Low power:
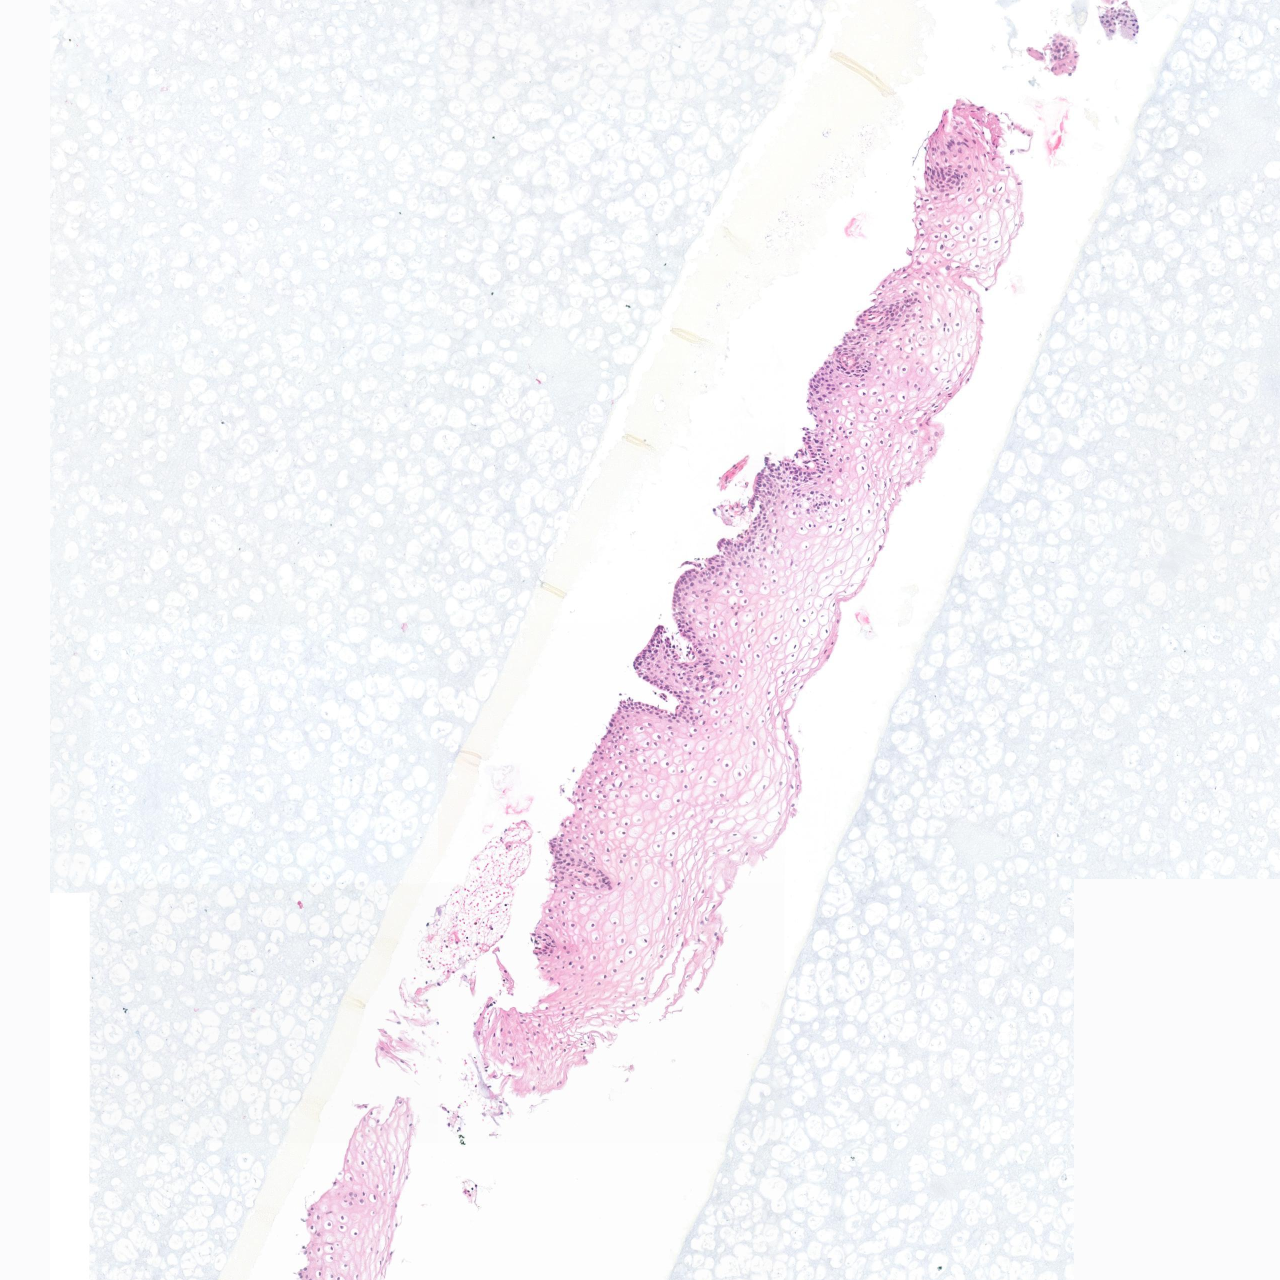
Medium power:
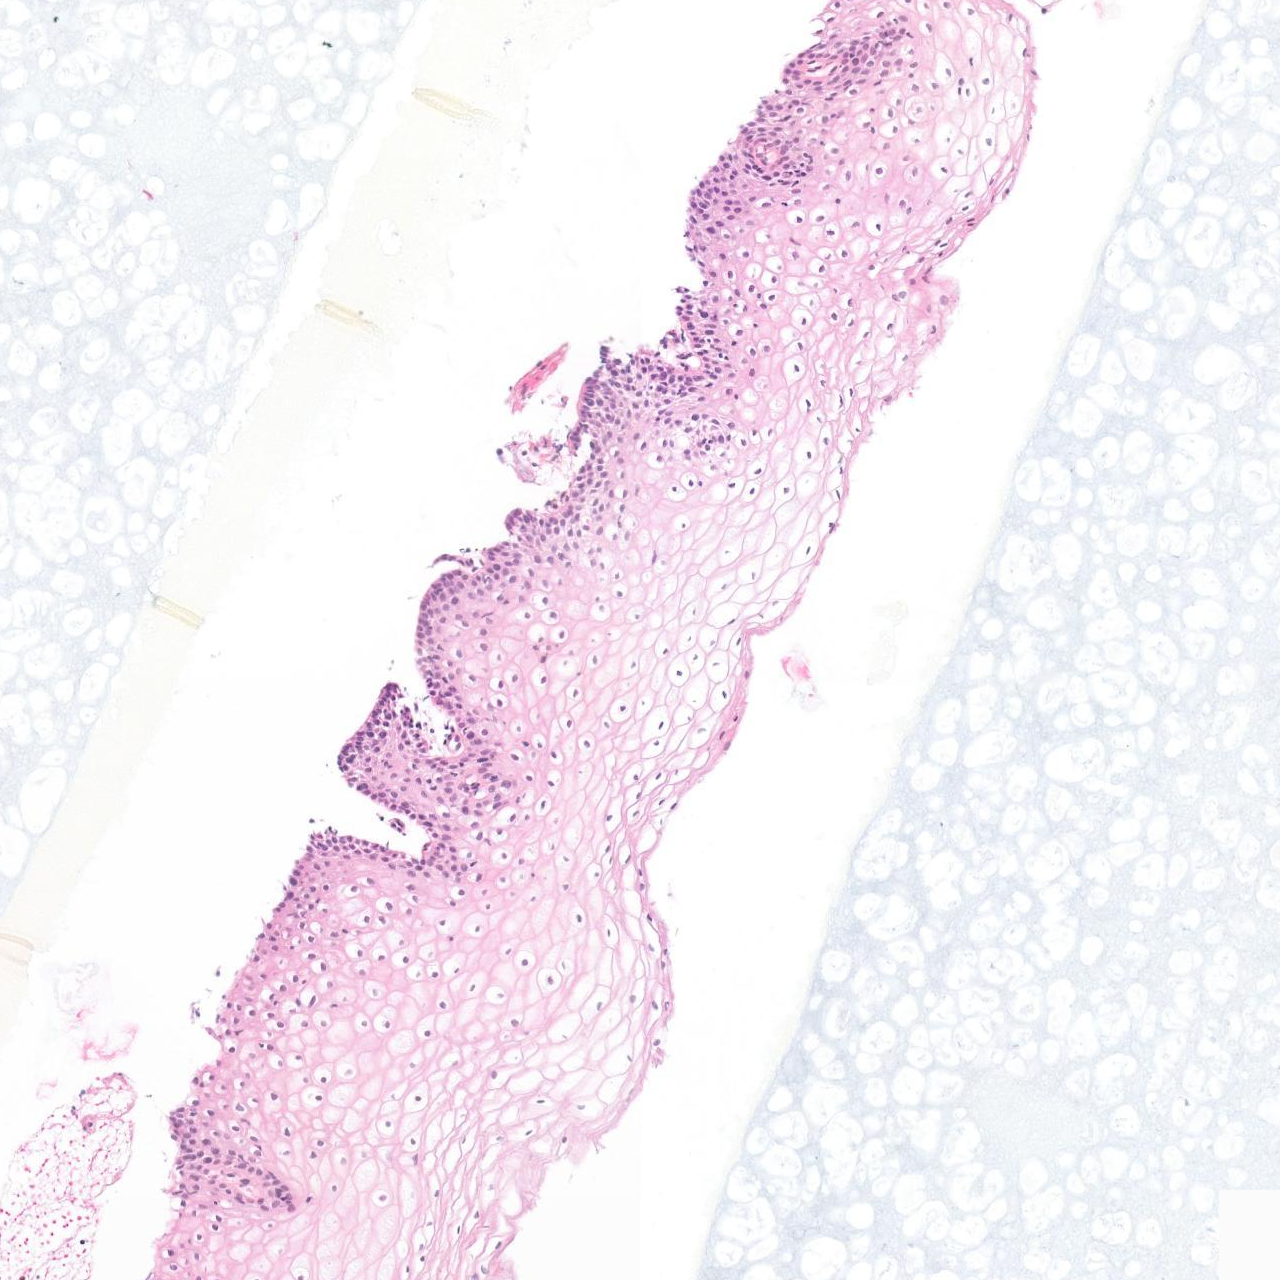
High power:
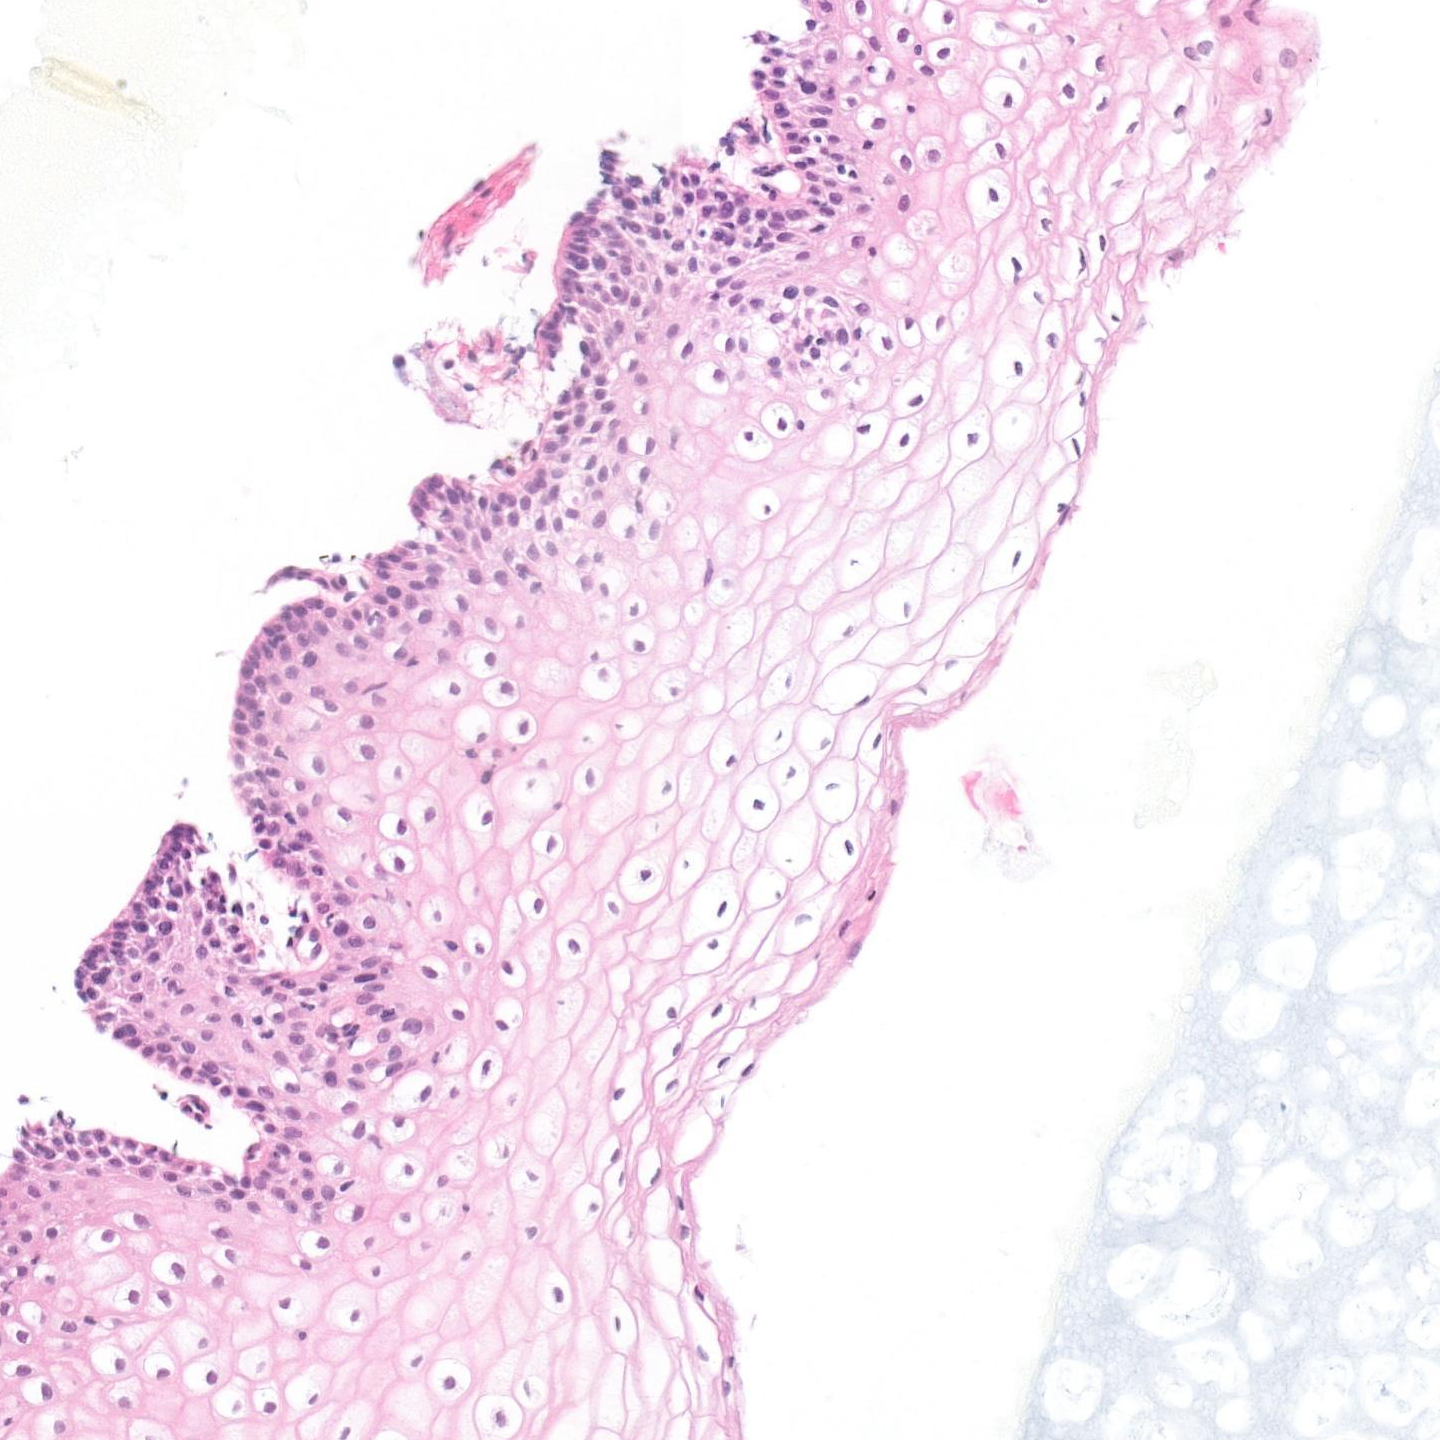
Biopsy of the uterine cervix.
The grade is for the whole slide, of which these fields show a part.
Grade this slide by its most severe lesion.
Benign (normal or subnormal).